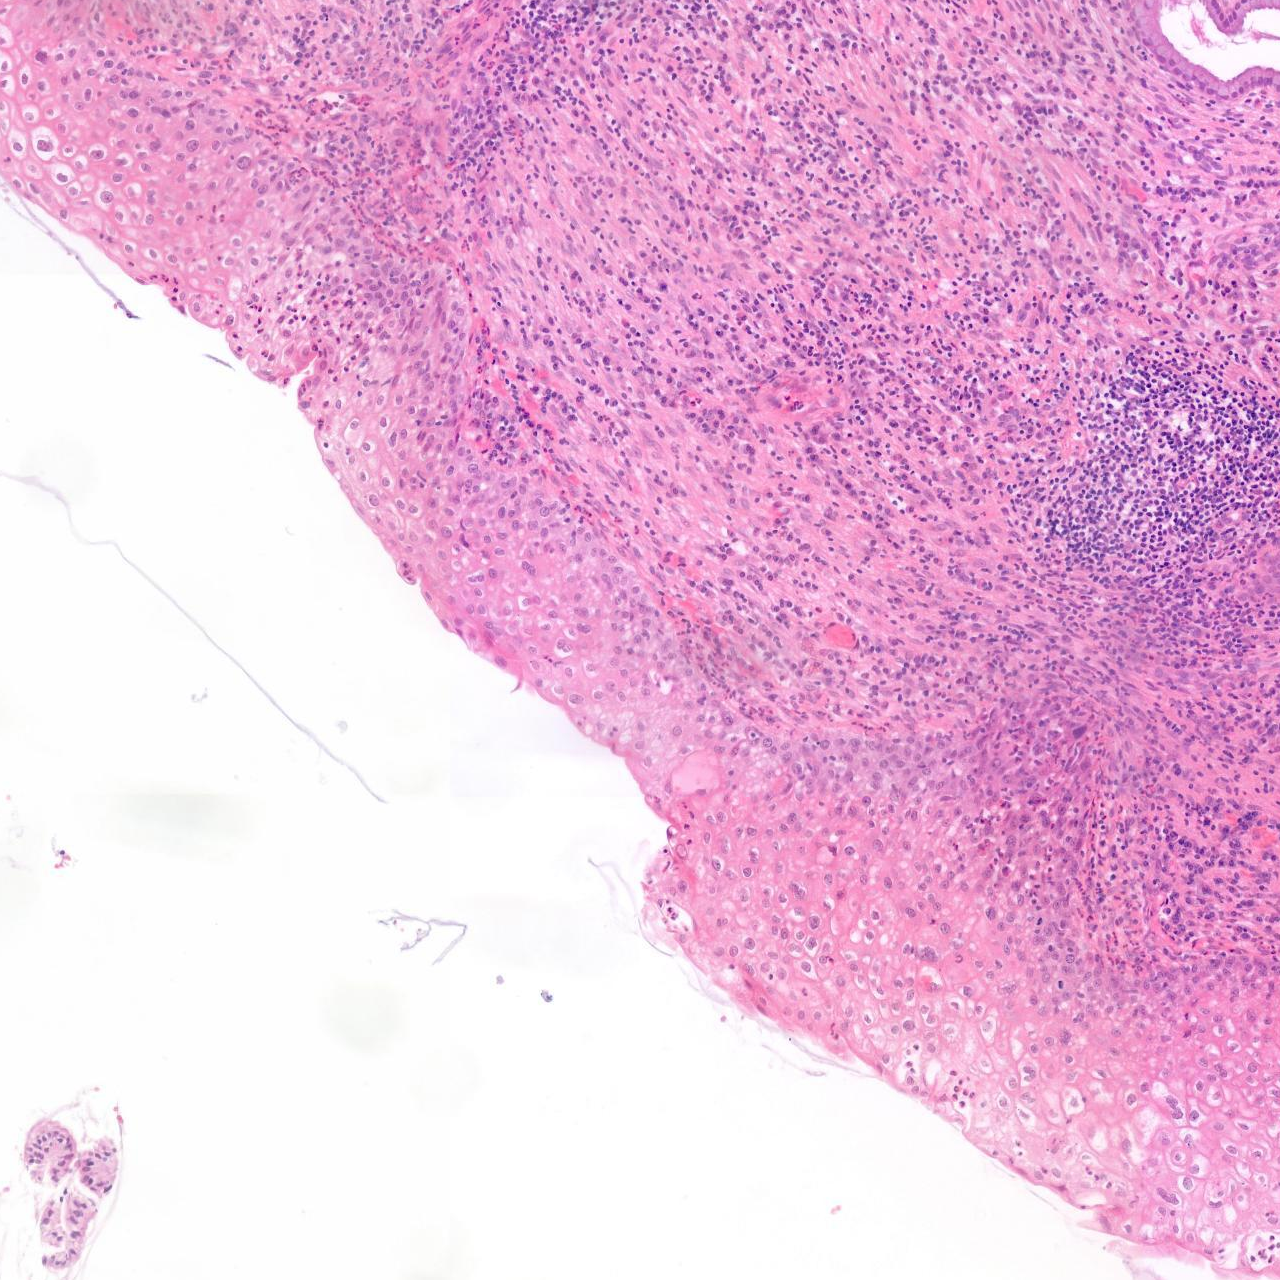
Biopsy of the uterine cervix.
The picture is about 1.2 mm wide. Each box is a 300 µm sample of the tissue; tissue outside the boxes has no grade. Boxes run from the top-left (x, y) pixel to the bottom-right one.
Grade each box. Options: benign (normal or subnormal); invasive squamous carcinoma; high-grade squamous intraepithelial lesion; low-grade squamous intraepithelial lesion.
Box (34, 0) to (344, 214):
Low-grade squamous intraepithelial lesion.
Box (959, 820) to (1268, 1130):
Low-grade squamous intraepithelial lesion.
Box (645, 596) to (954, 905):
Low-grade squamous intraepithelial lesion.